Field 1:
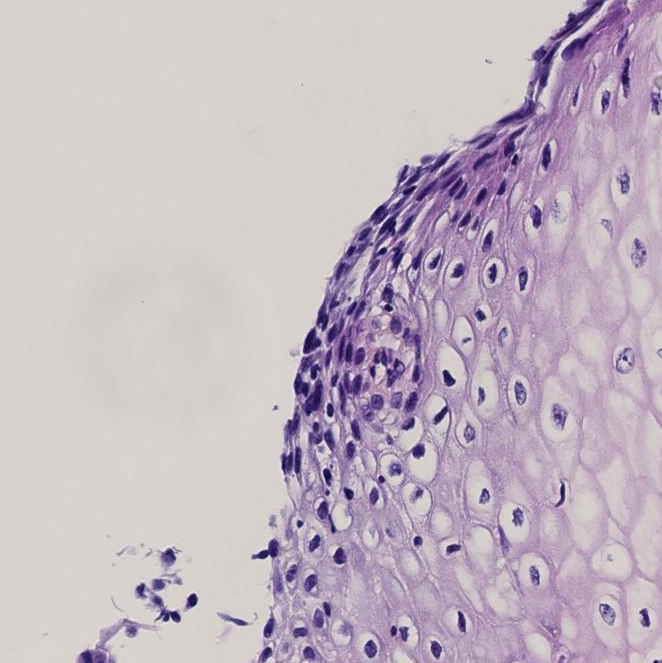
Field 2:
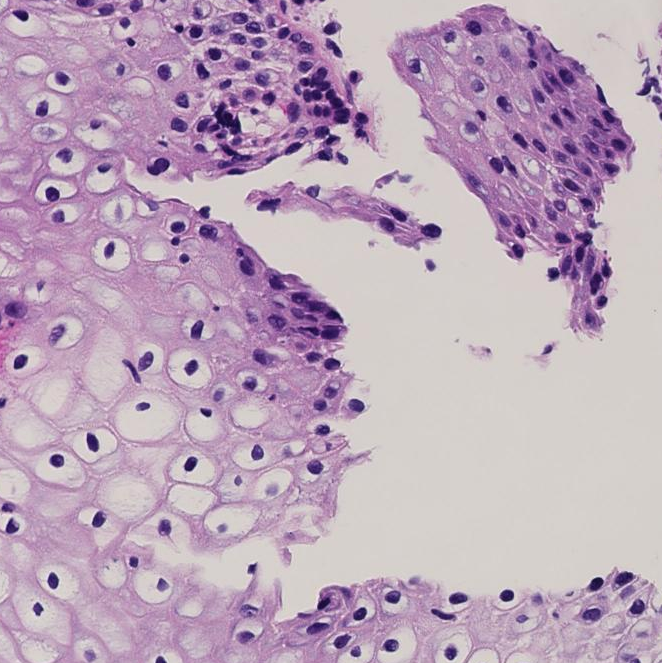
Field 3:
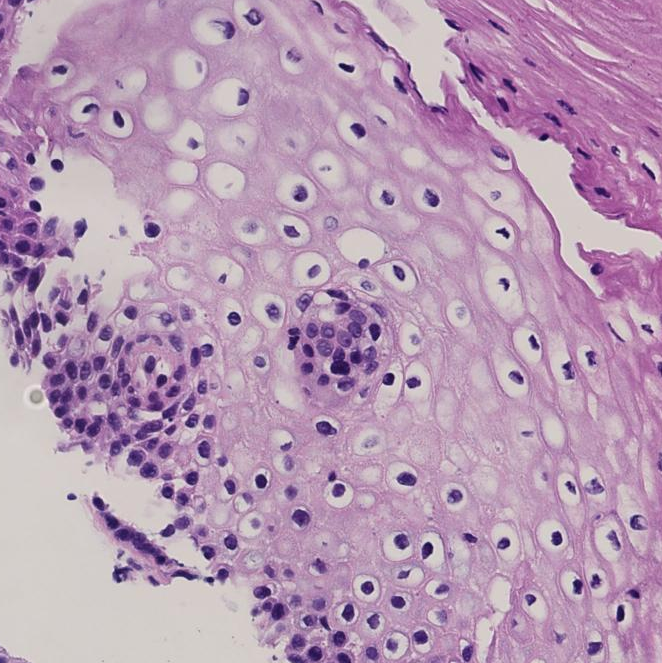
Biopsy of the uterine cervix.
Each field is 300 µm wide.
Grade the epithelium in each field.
Field 1: benign (normal or subnormal).
Field 2: benign (normal or subnormal).
Field 3: benign (normal or subnormal).